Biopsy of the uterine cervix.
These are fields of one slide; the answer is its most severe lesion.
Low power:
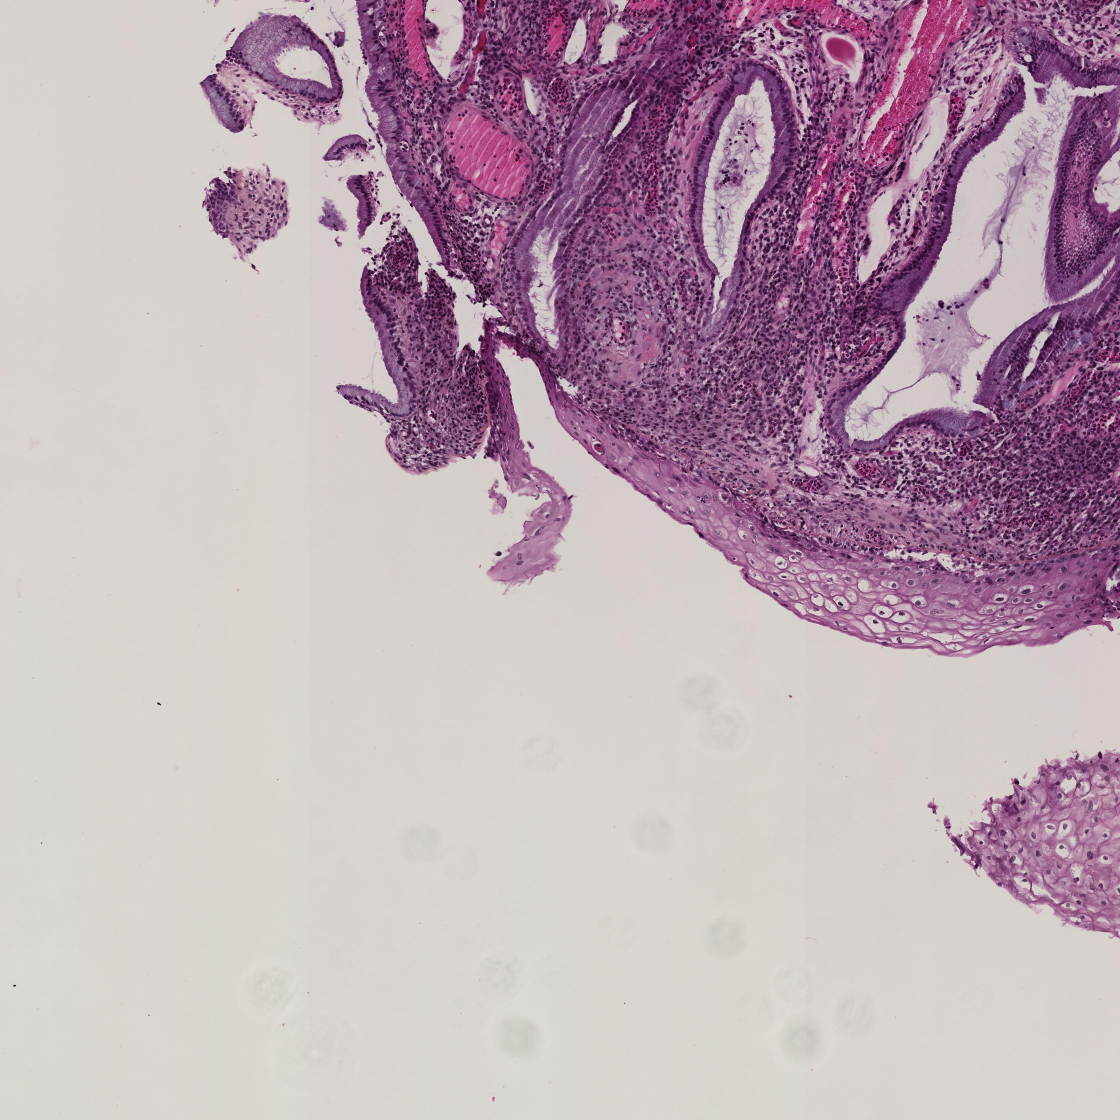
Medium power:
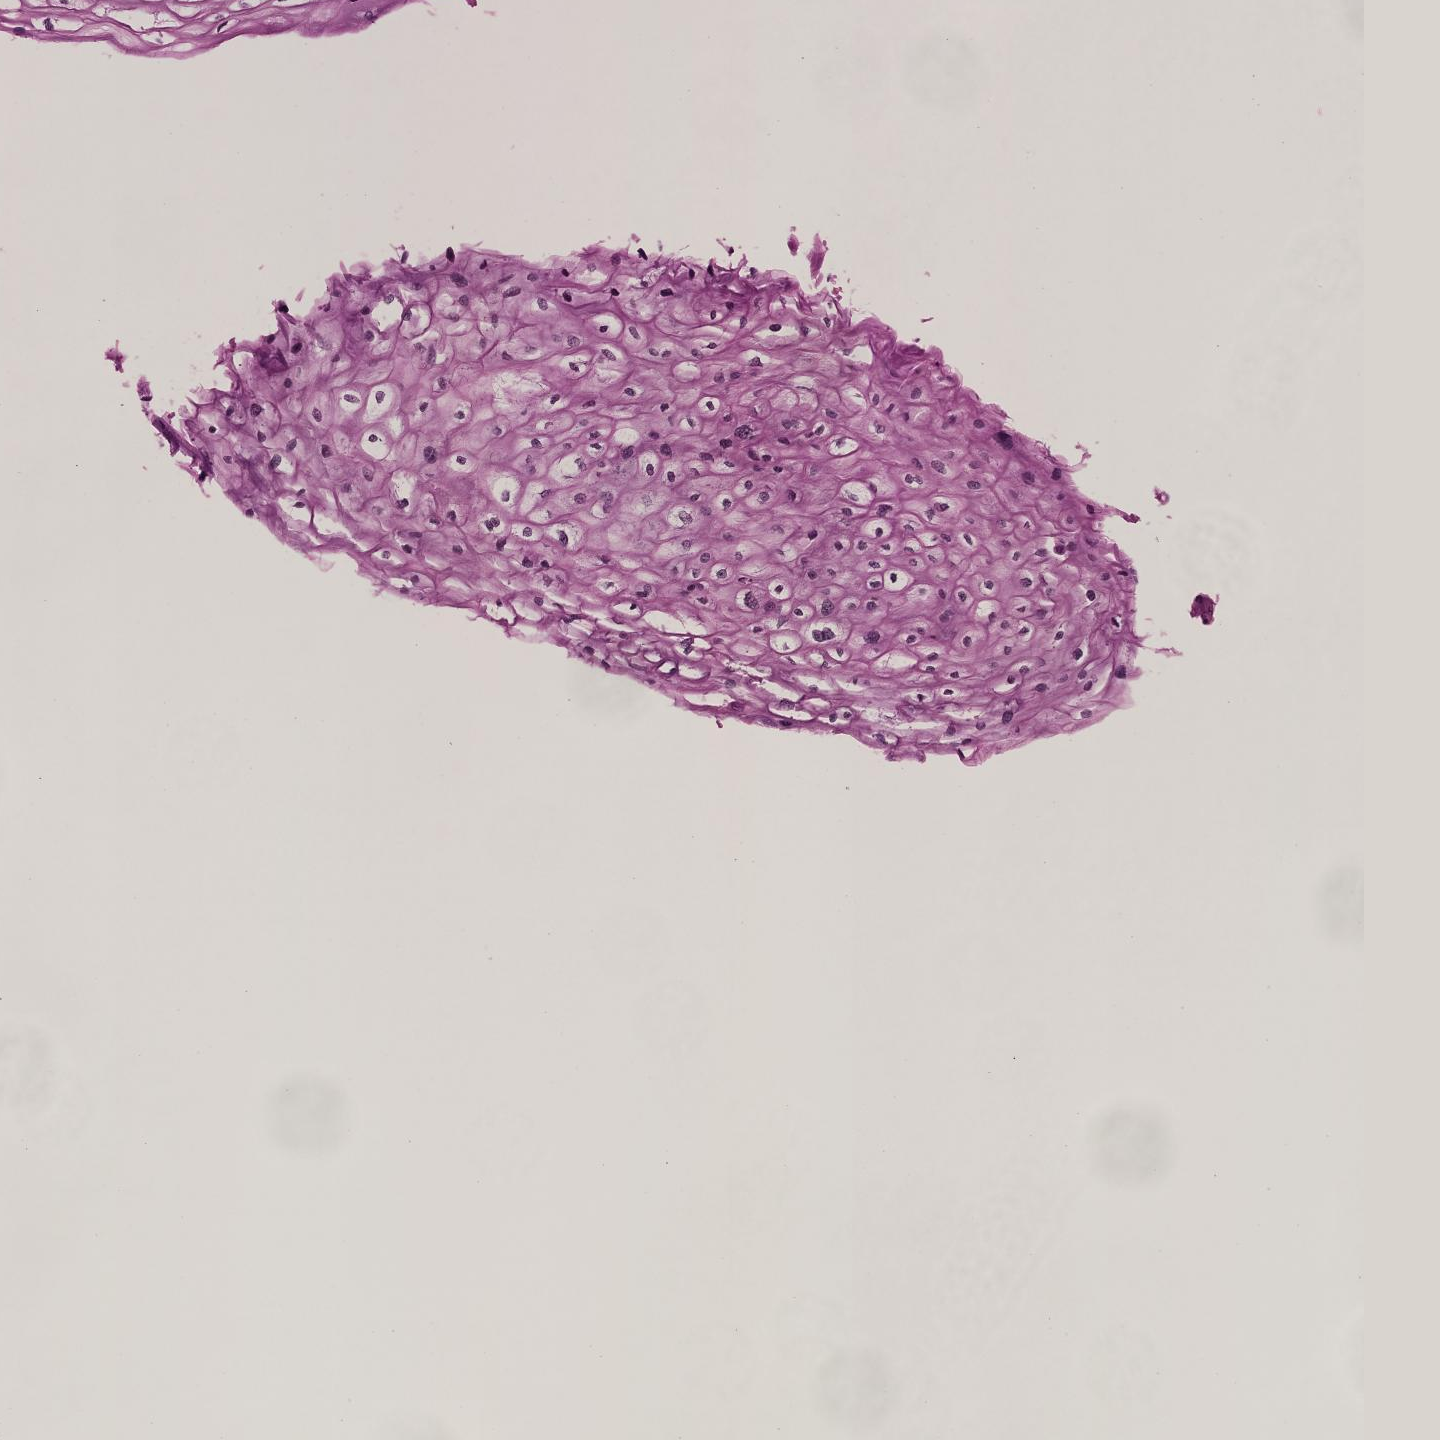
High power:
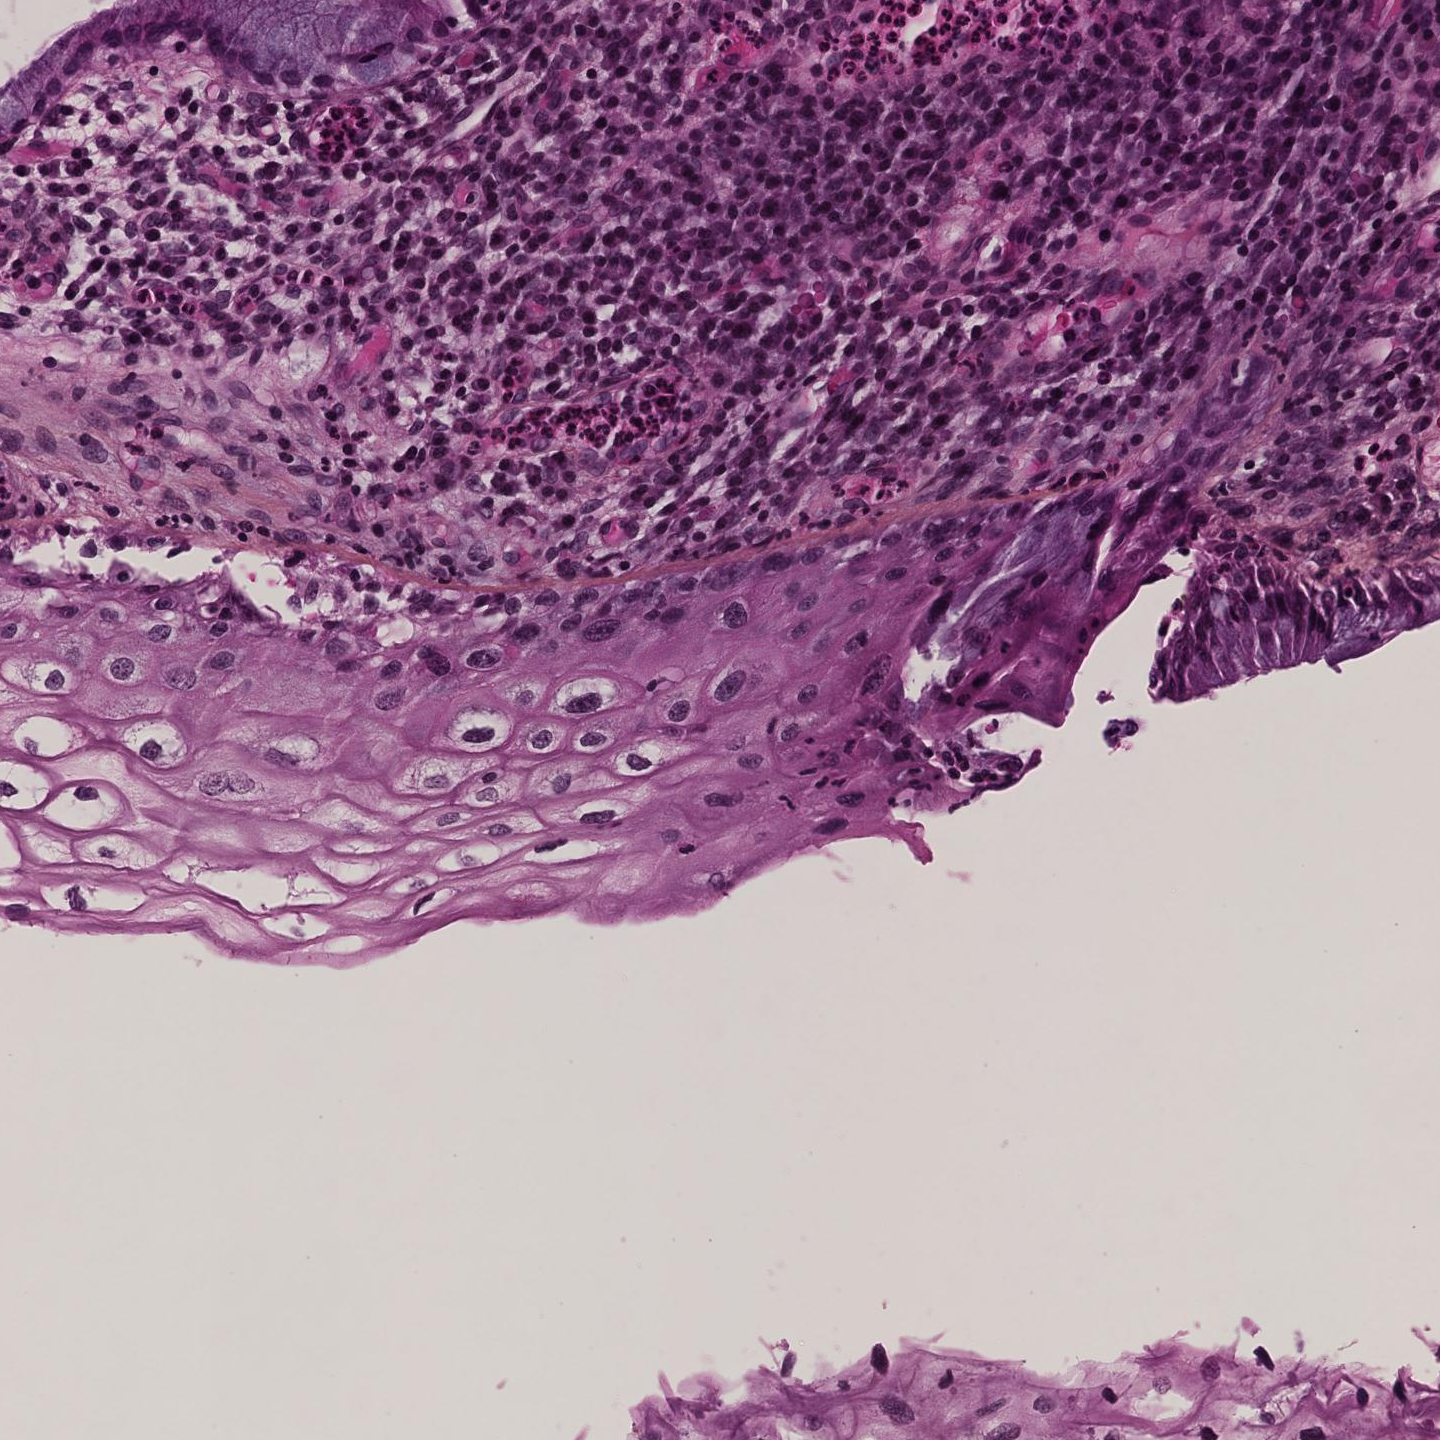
Low-grade squamous intraepithelial lesion.